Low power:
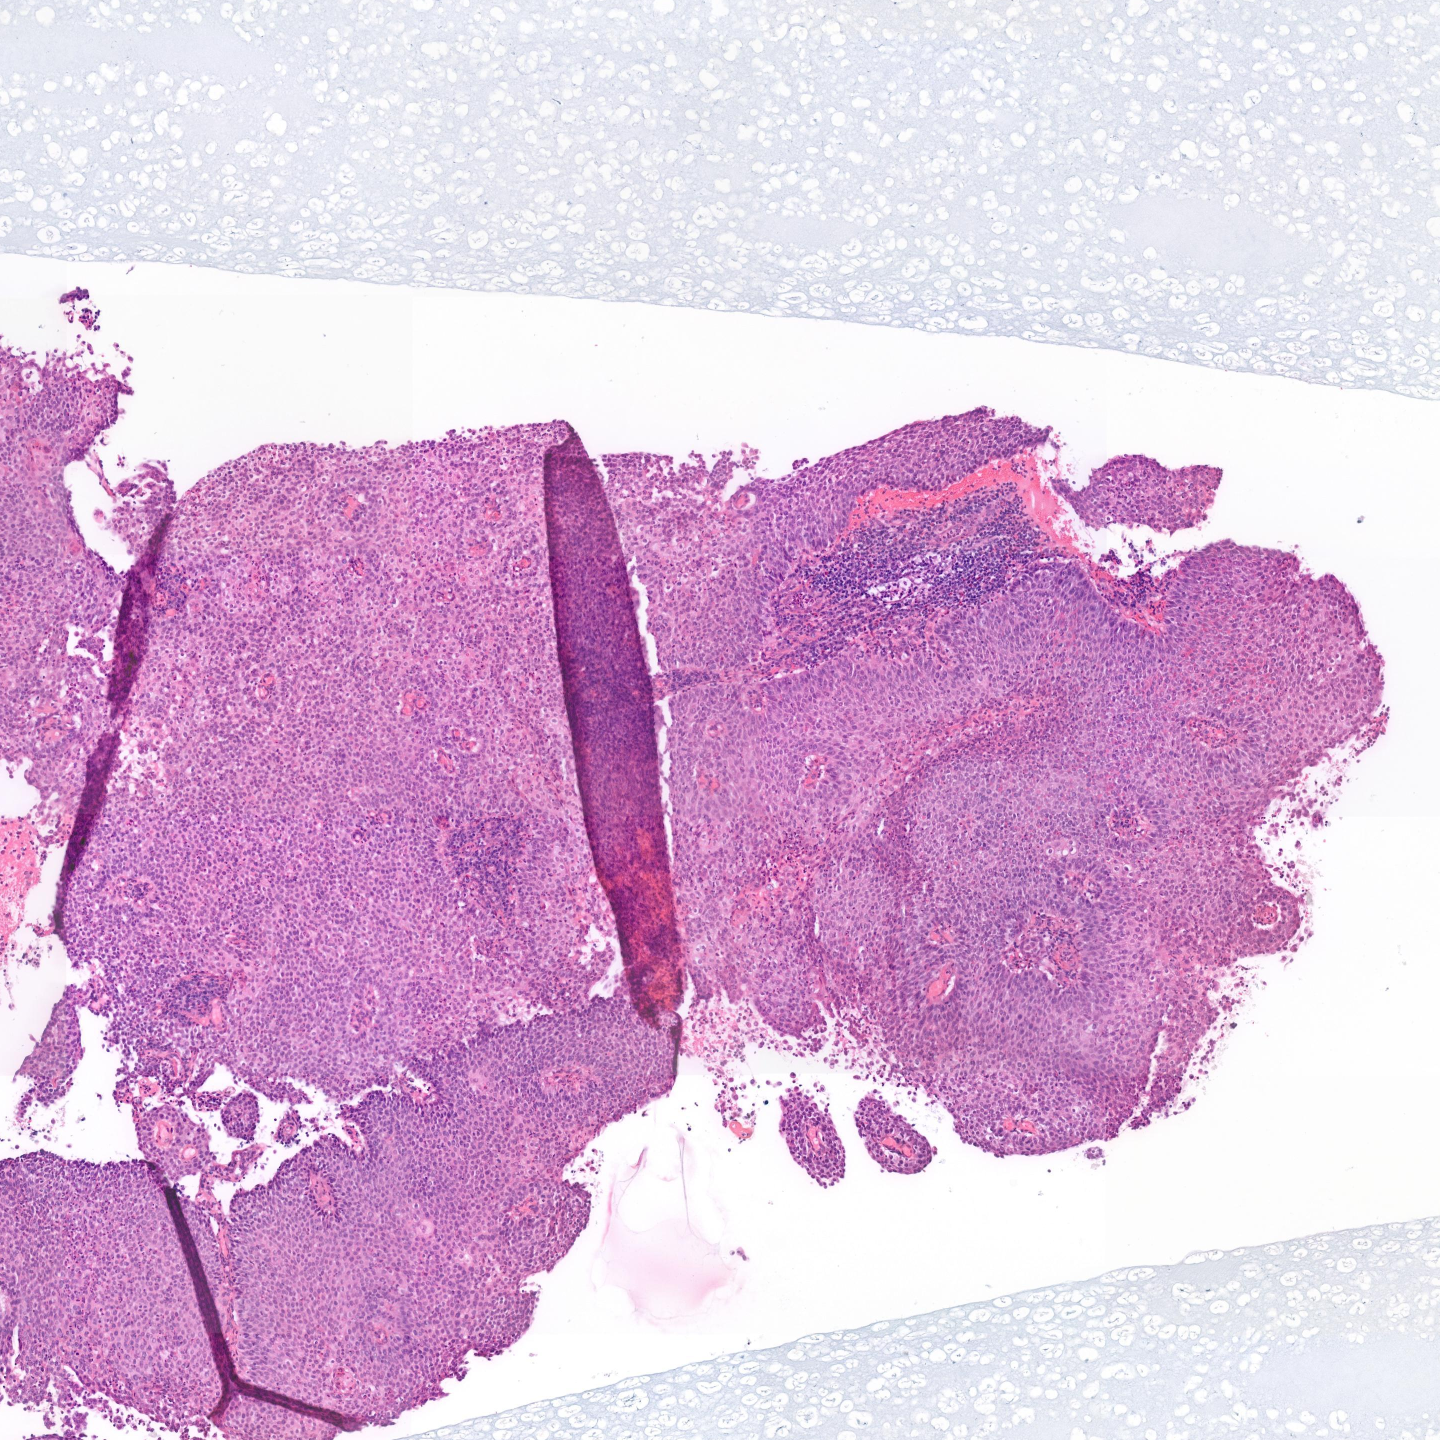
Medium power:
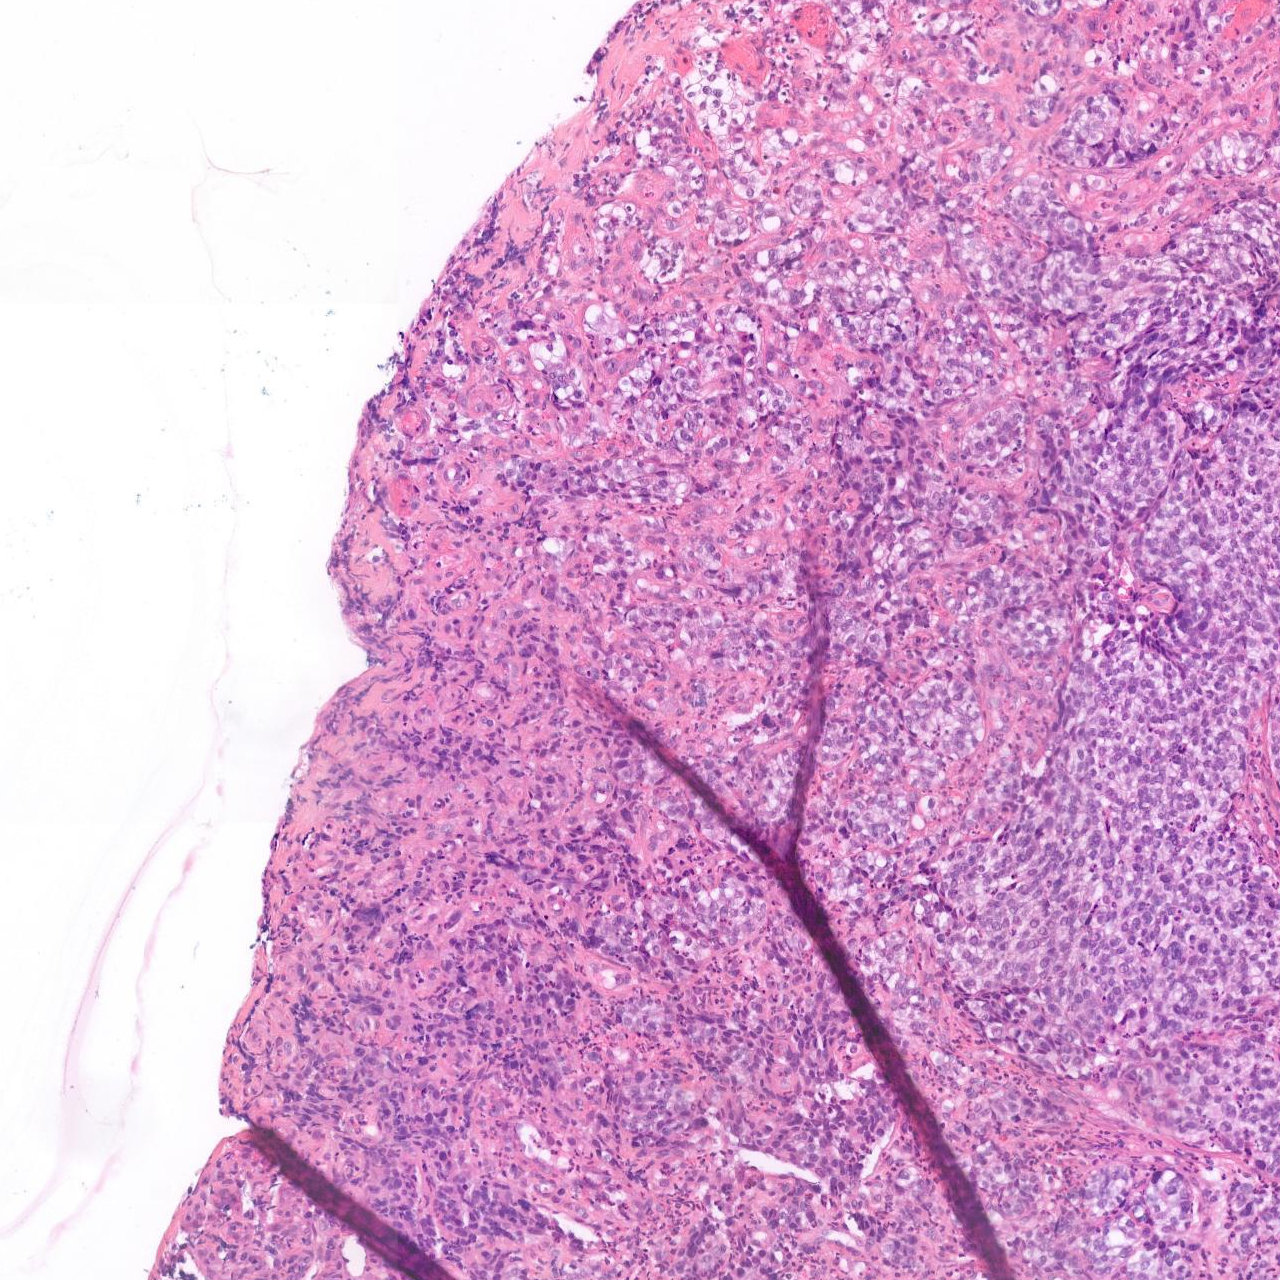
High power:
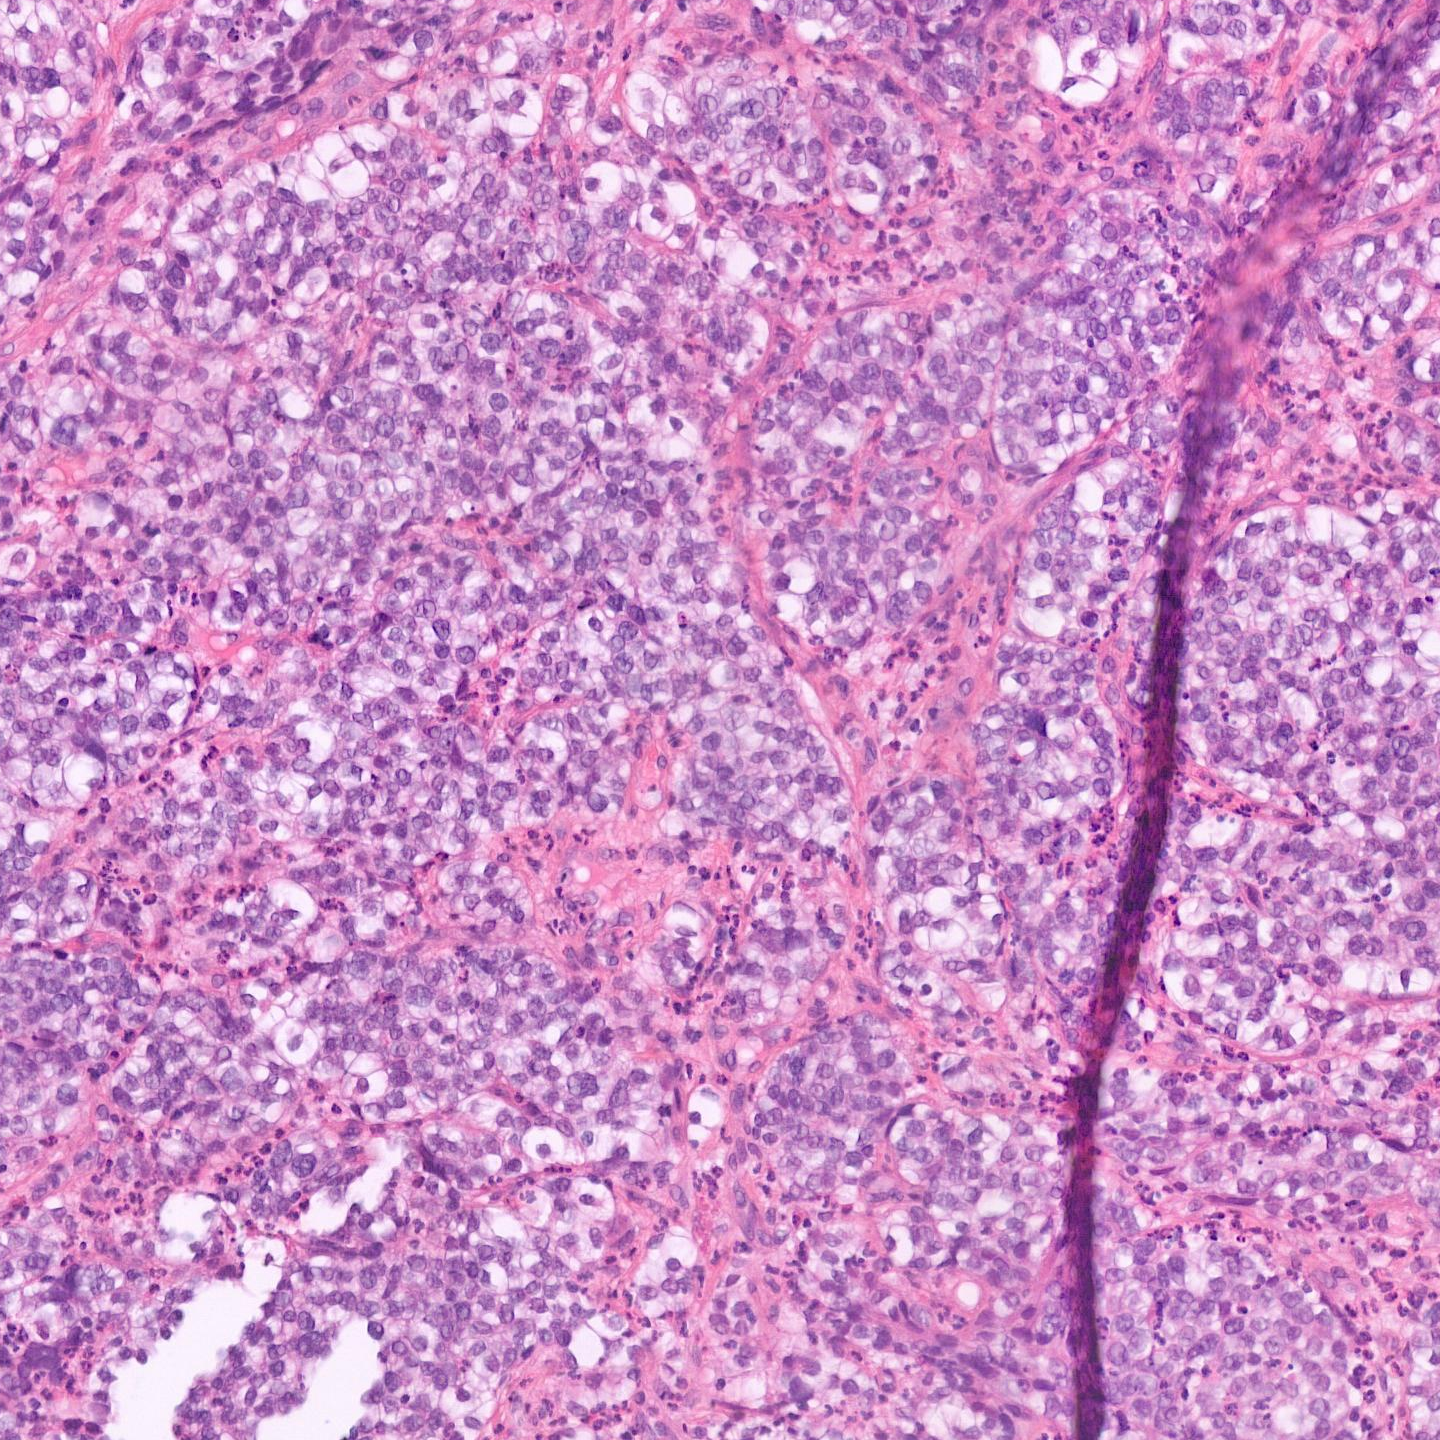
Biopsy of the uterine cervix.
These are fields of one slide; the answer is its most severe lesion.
Most severe finding on the slide: invasive cancer (squamous carcinoma).